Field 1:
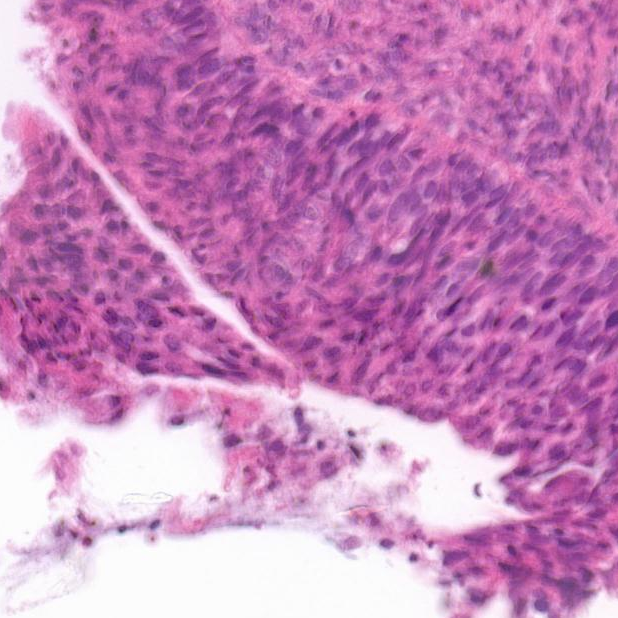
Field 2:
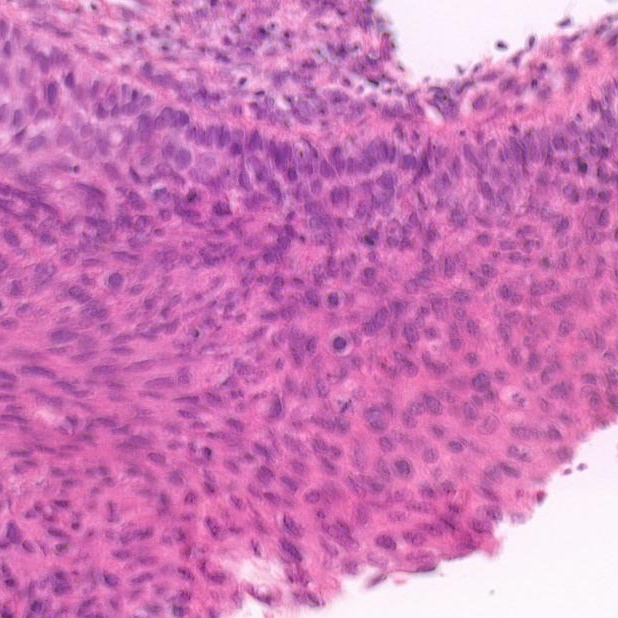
Biopsy of the uterine cervix.
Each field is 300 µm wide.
Field 1: high-grade squamous intraepithelial lesion.
Field 2: high-grade squamous intraepithelial lesion.